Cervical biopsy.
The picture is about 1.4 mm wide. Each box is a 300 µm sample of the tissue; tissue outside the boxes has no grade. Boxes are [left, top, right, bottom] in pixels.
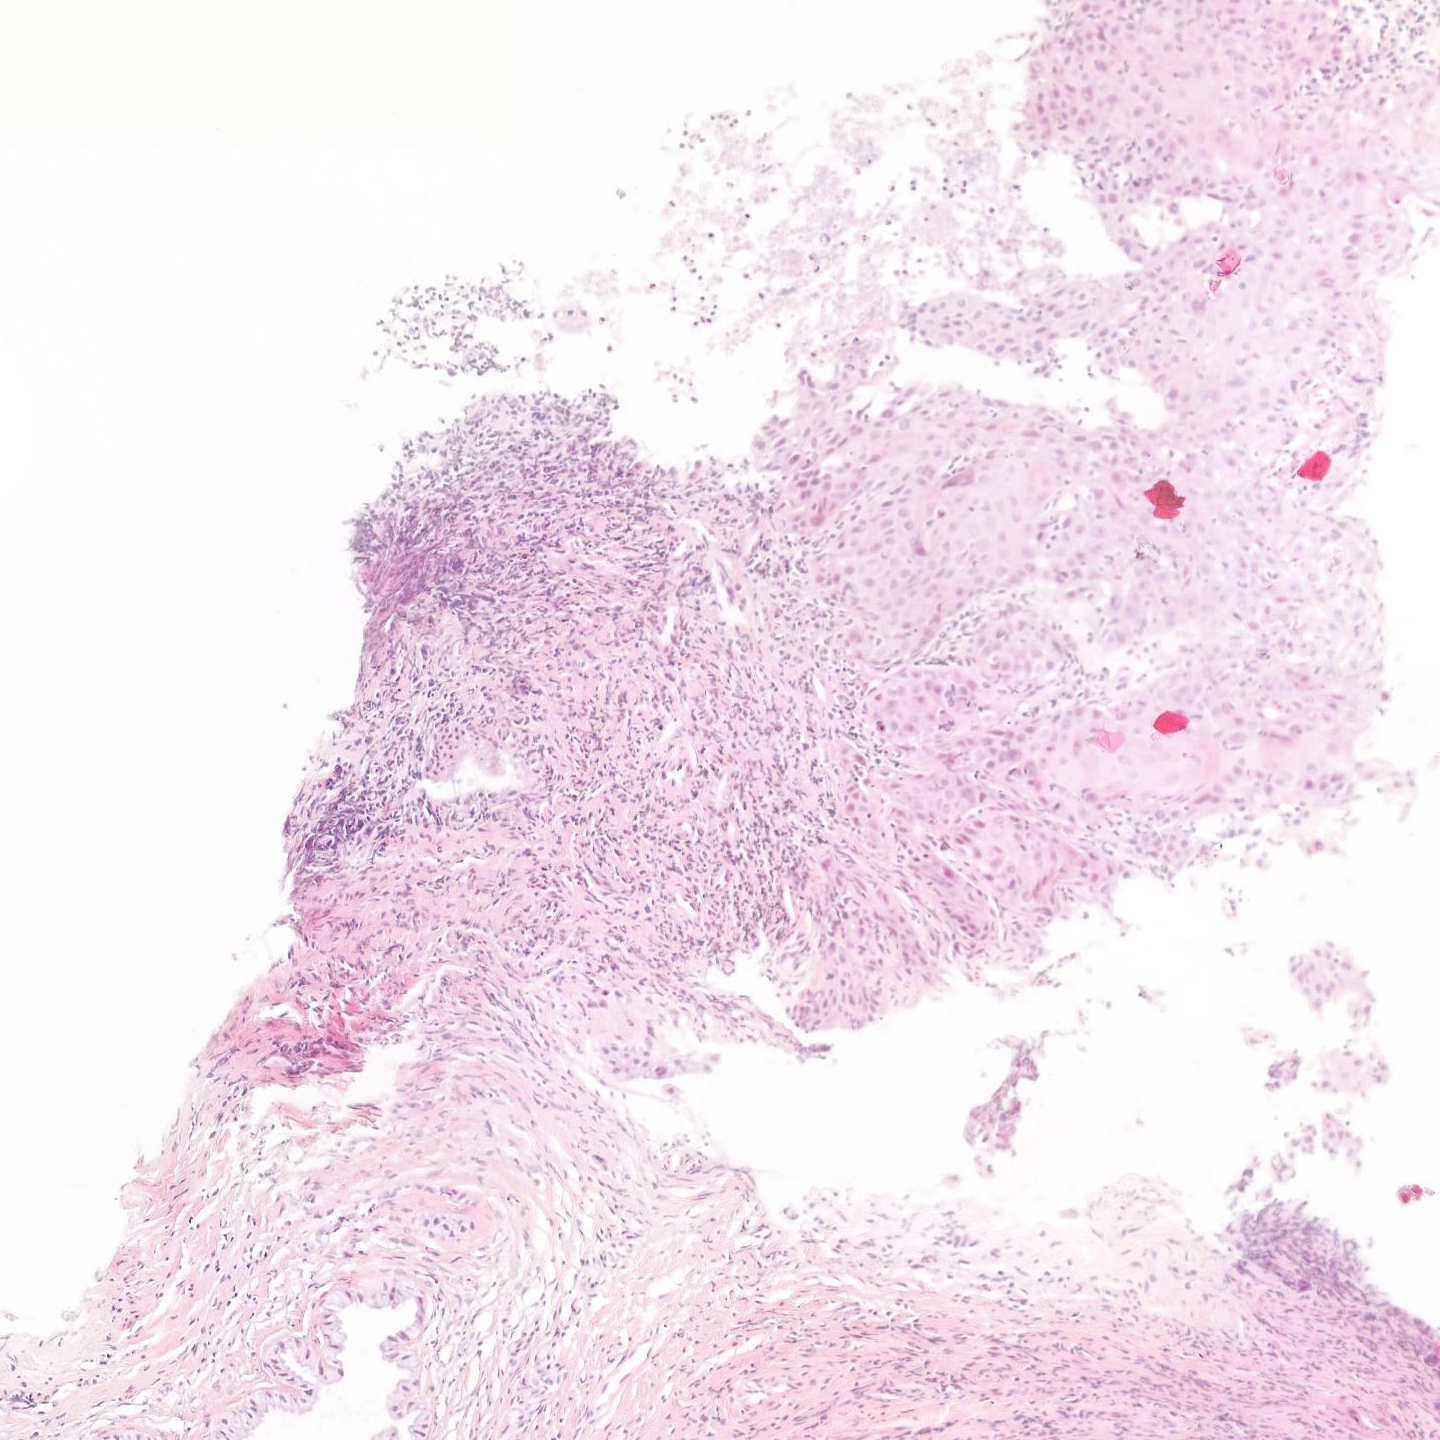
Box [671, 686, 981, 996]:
Invasive squamous carcinoma.